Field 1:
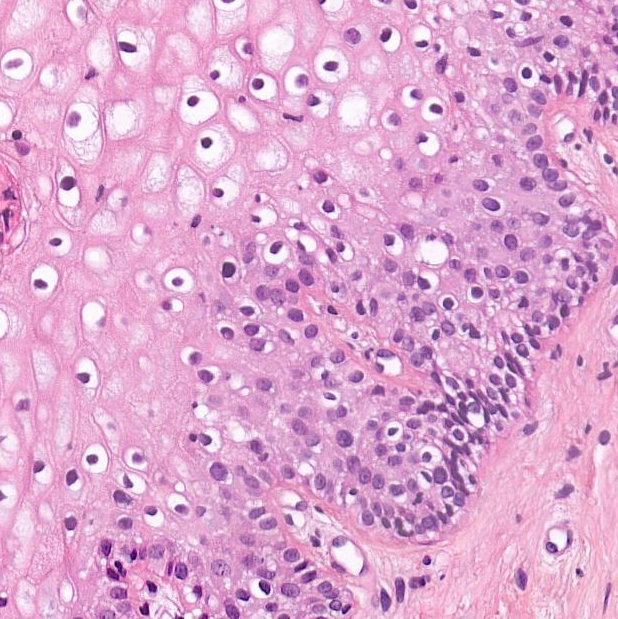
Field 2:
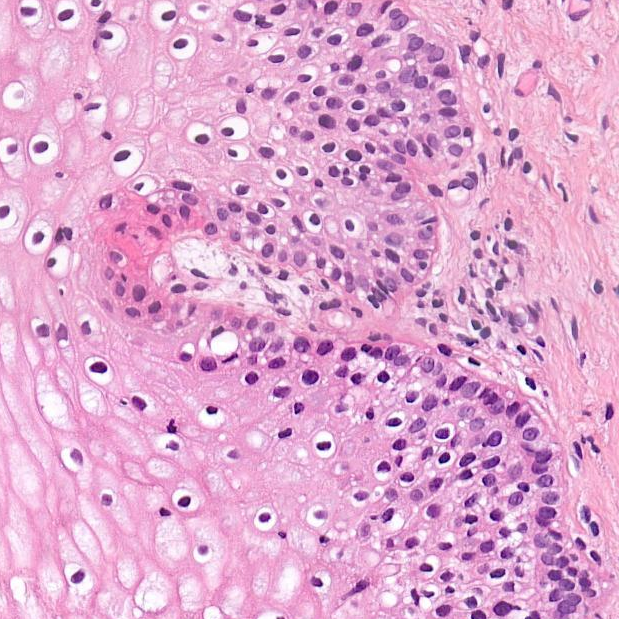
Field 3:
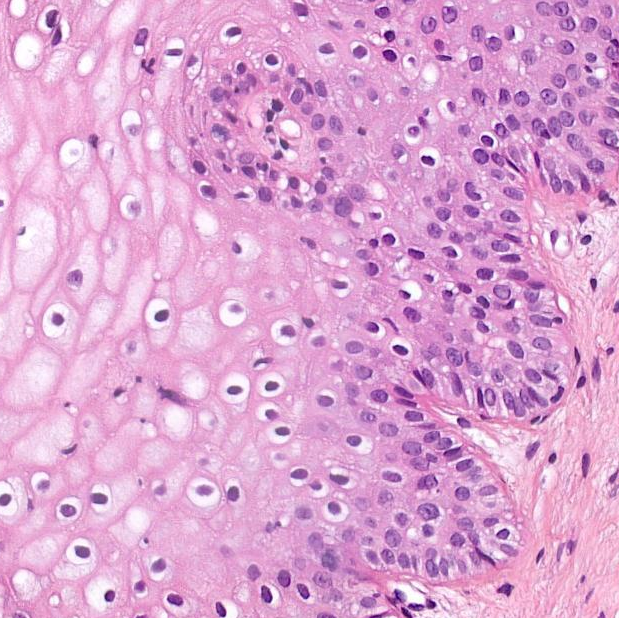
Biopsy of the uterine cervix.
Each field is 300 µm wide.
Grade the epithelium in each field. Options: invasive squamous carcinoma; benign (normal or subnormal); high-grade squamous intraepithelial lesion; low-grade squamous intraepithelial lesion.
Field 1: benign (normal or subnormal).
Field 2: benign (normal or subnormal).
Field 3: benign (normal or subnormal).